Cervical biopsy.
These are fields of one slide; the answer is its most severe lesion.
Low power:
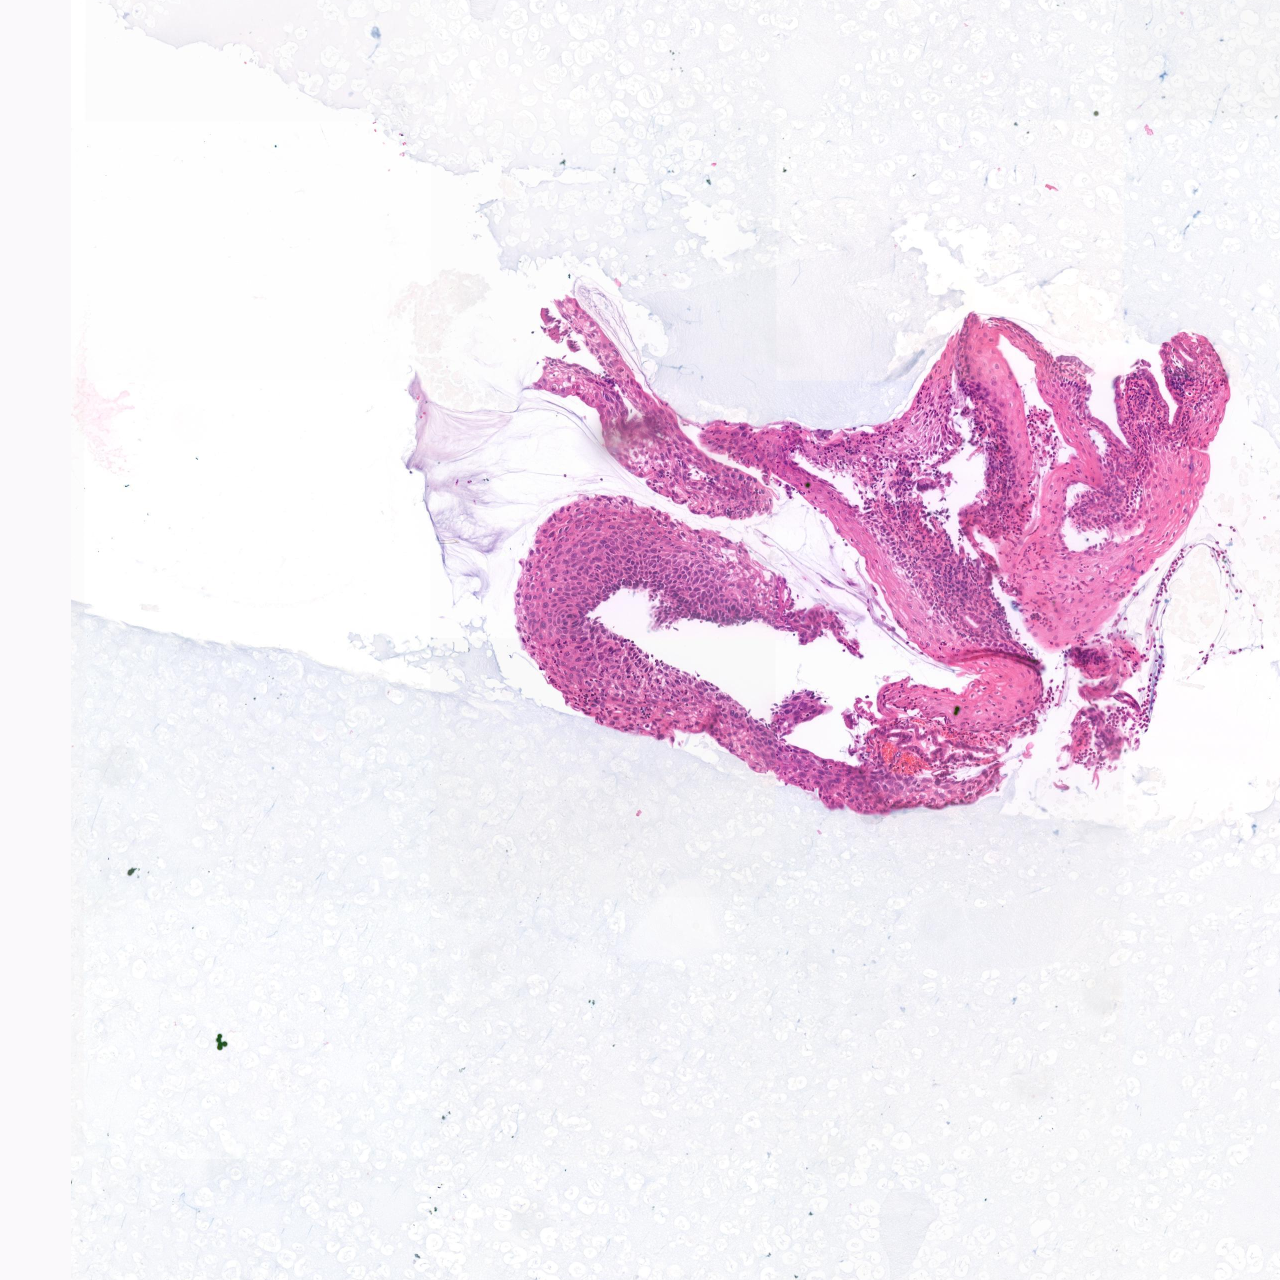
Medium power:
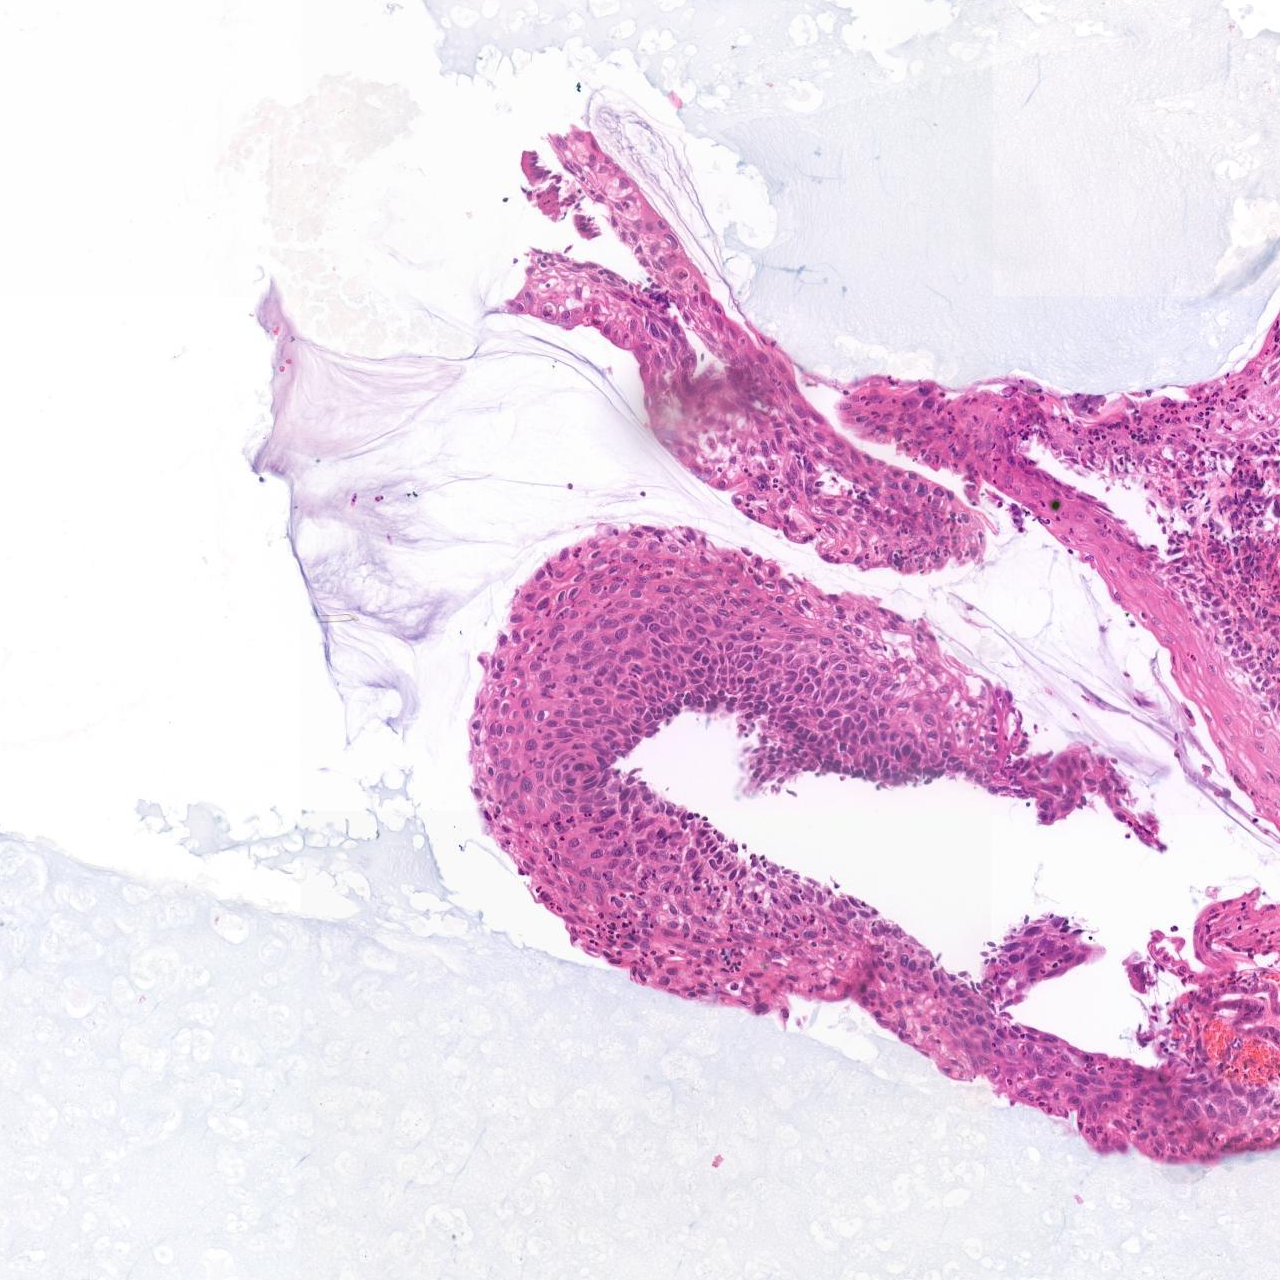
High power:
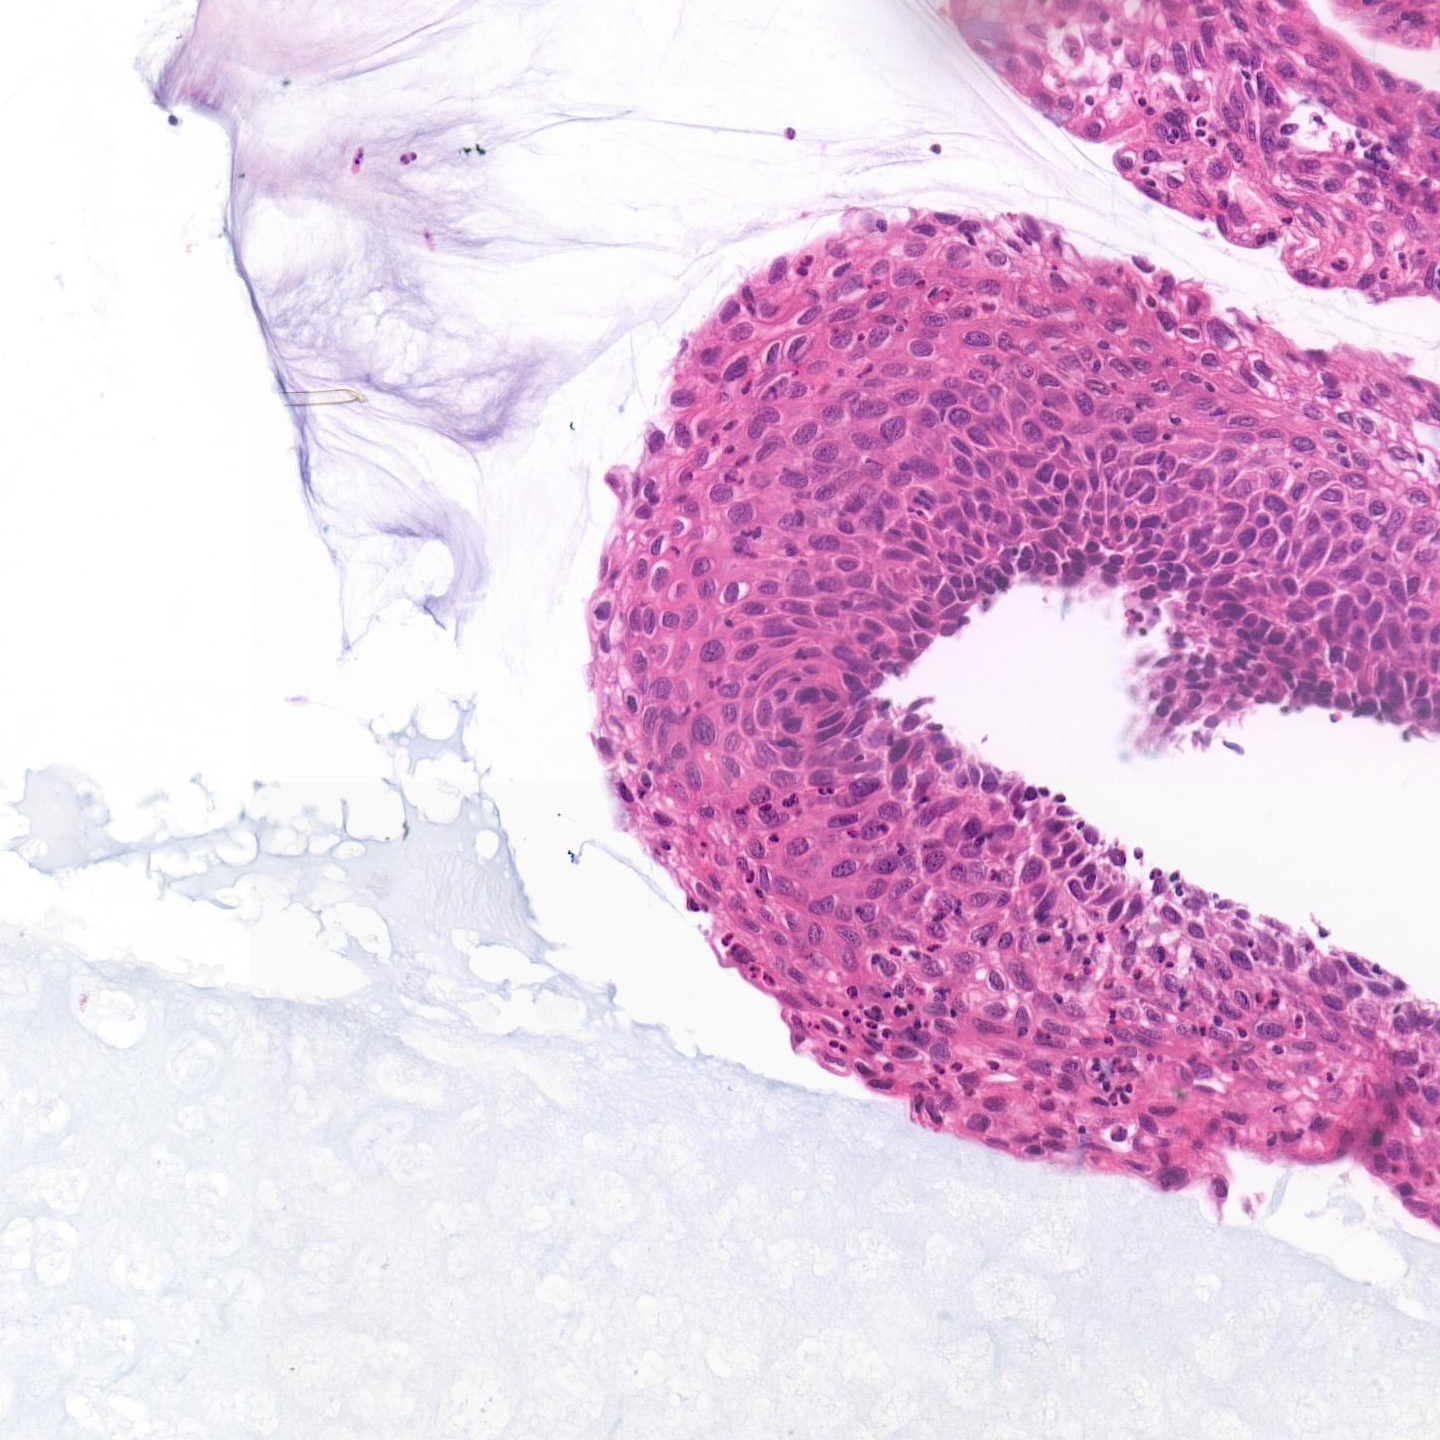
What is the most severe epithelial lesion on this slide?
High-grade squamous intraepithelial lesion.